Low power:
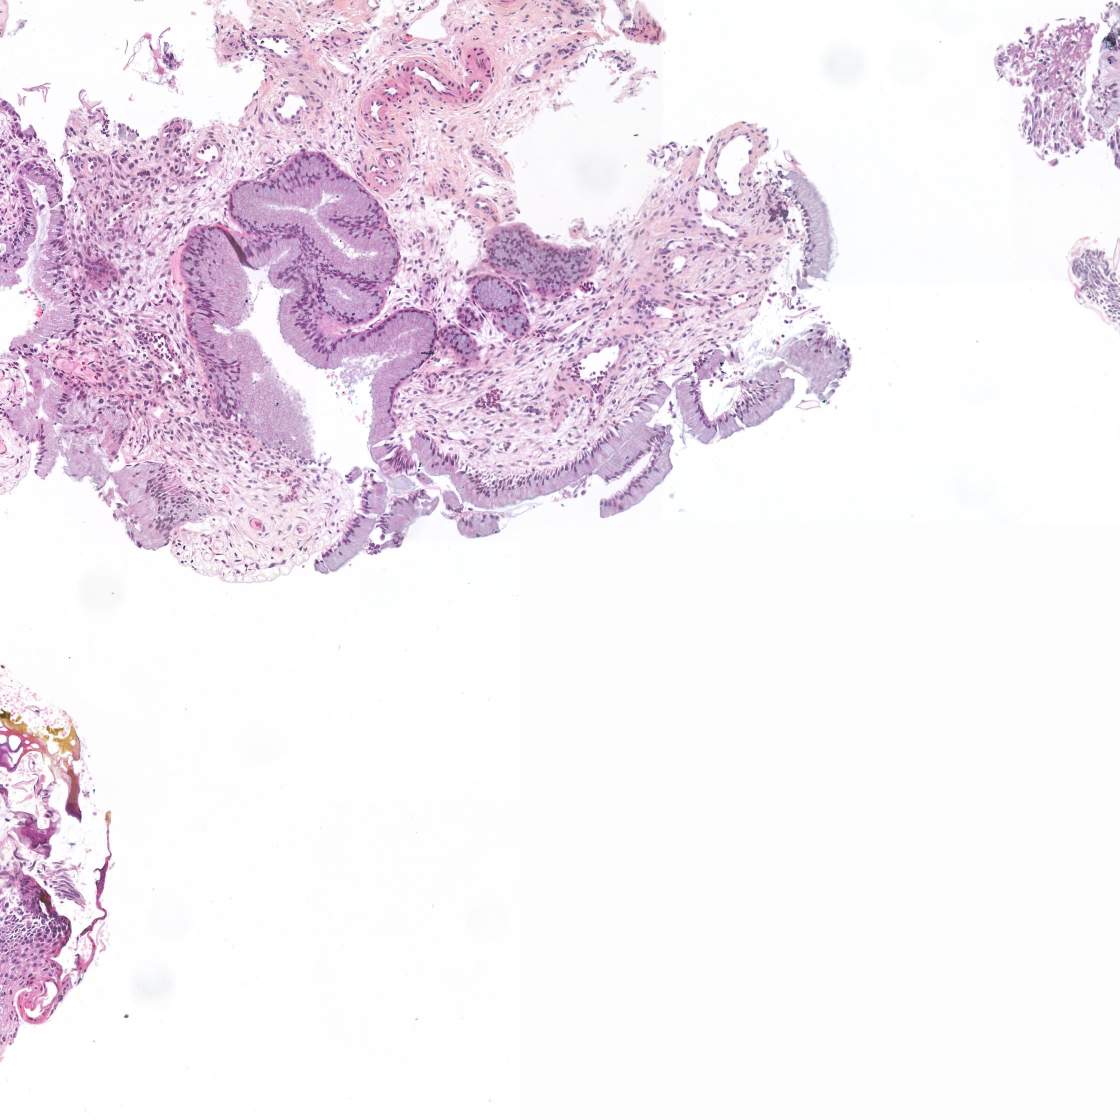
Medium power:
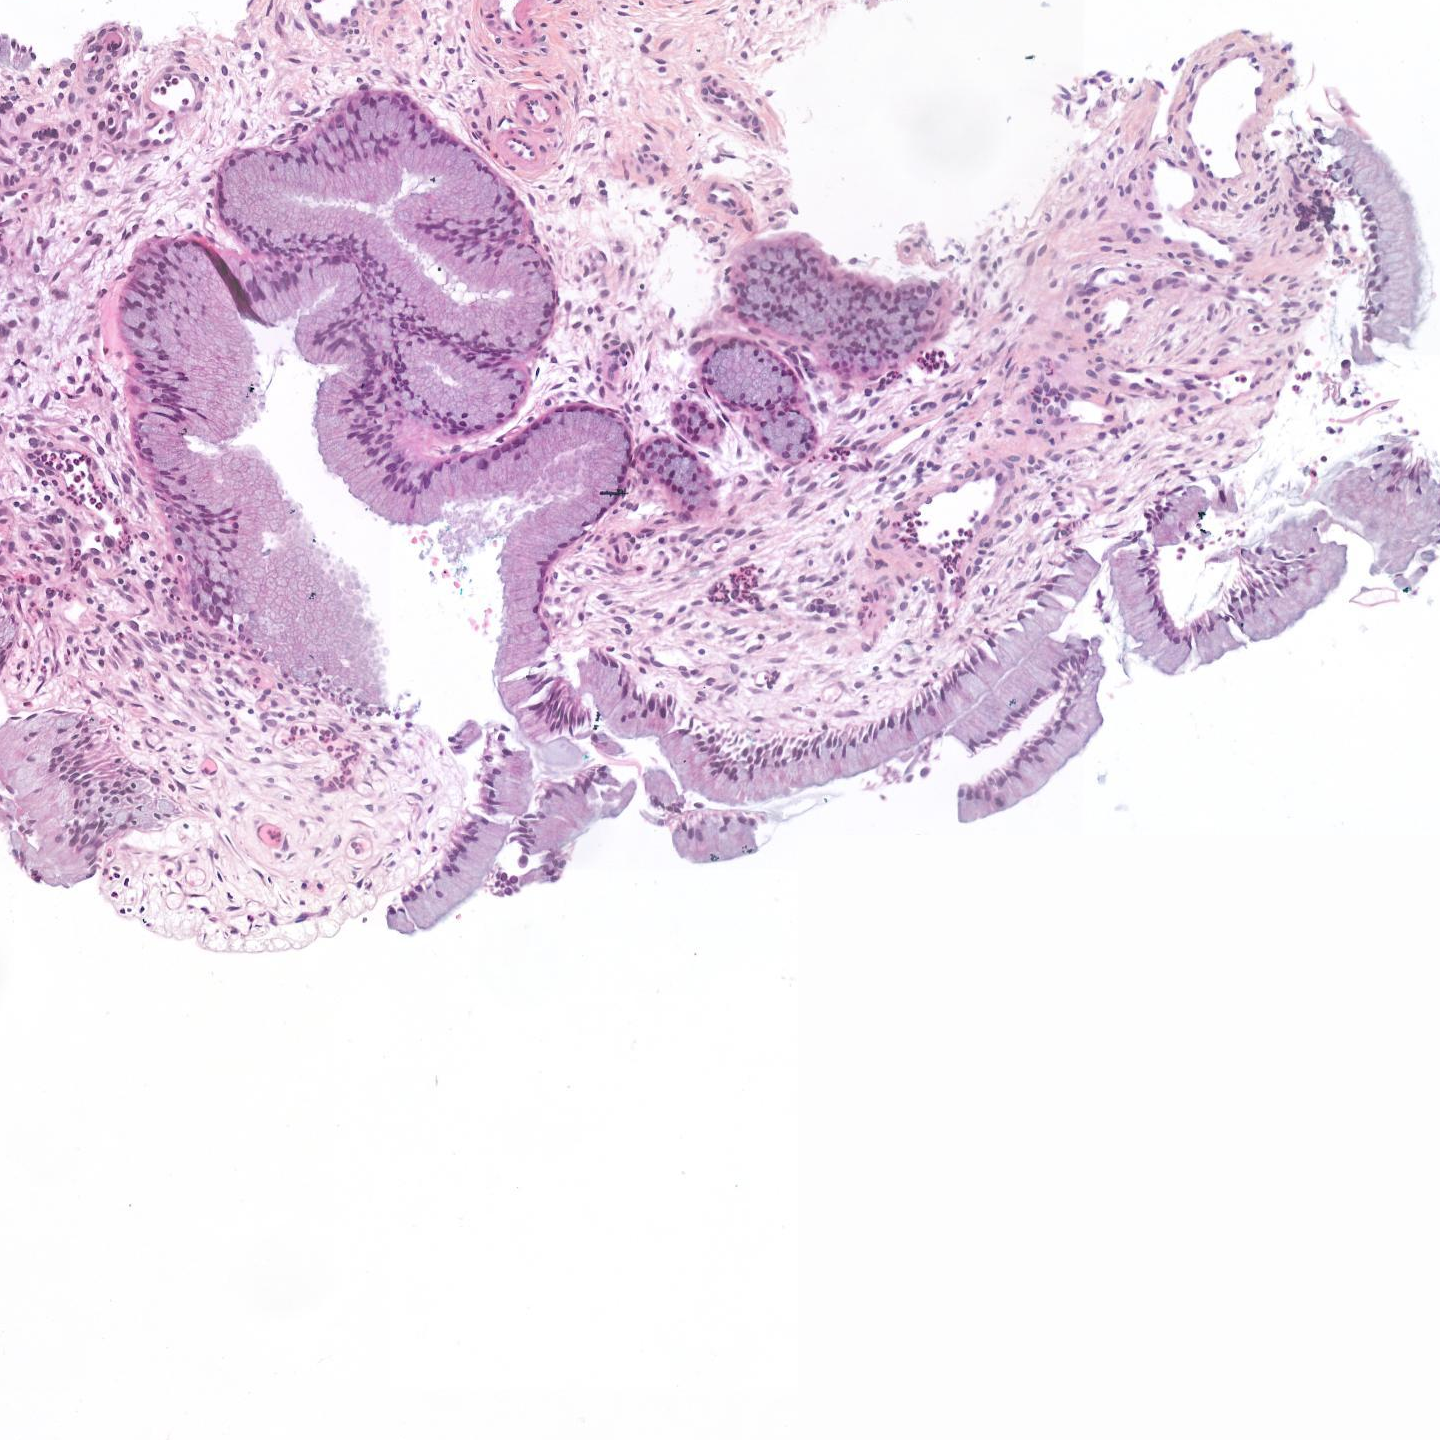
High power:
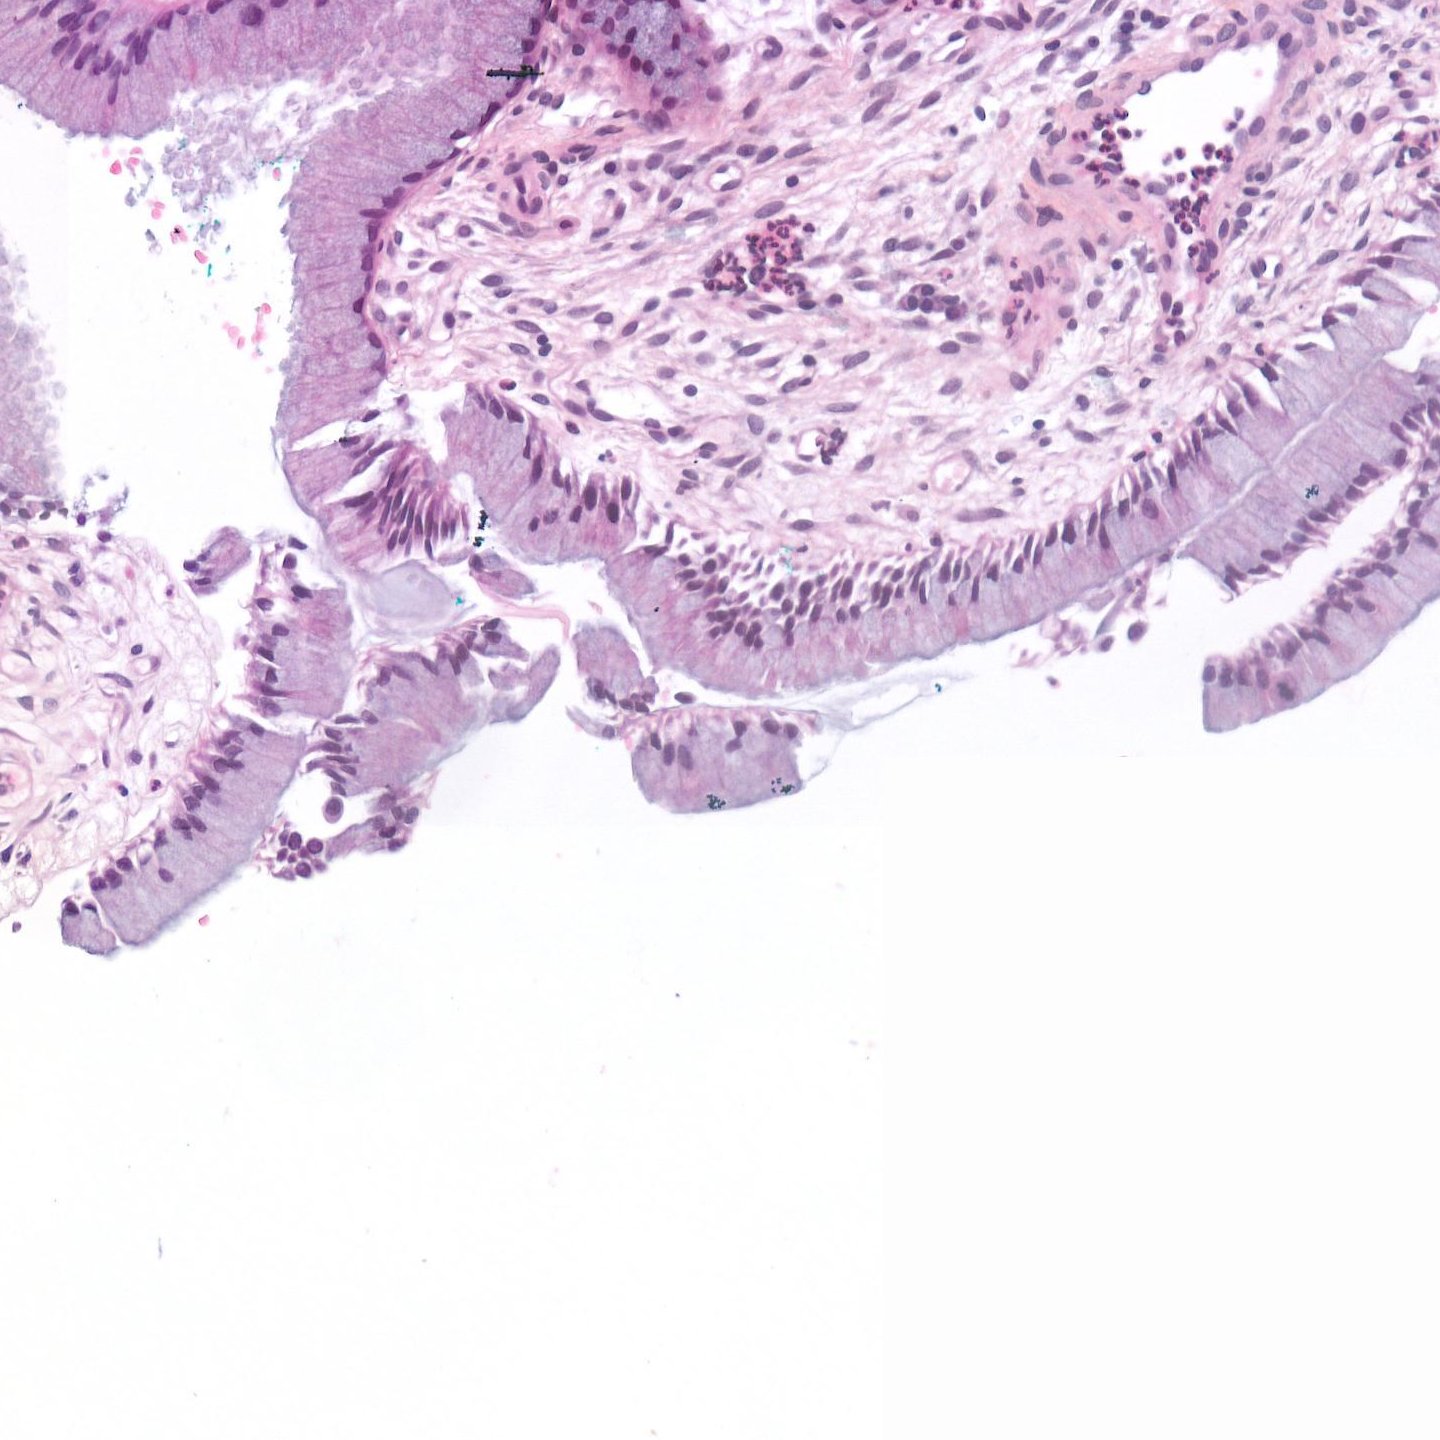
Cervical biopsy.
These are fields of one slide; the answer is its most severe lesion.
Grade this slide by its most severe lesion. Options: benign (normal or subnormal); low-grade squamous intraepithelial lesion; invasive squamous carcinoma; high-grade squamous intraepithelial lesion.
Benign (normal or subnormal).